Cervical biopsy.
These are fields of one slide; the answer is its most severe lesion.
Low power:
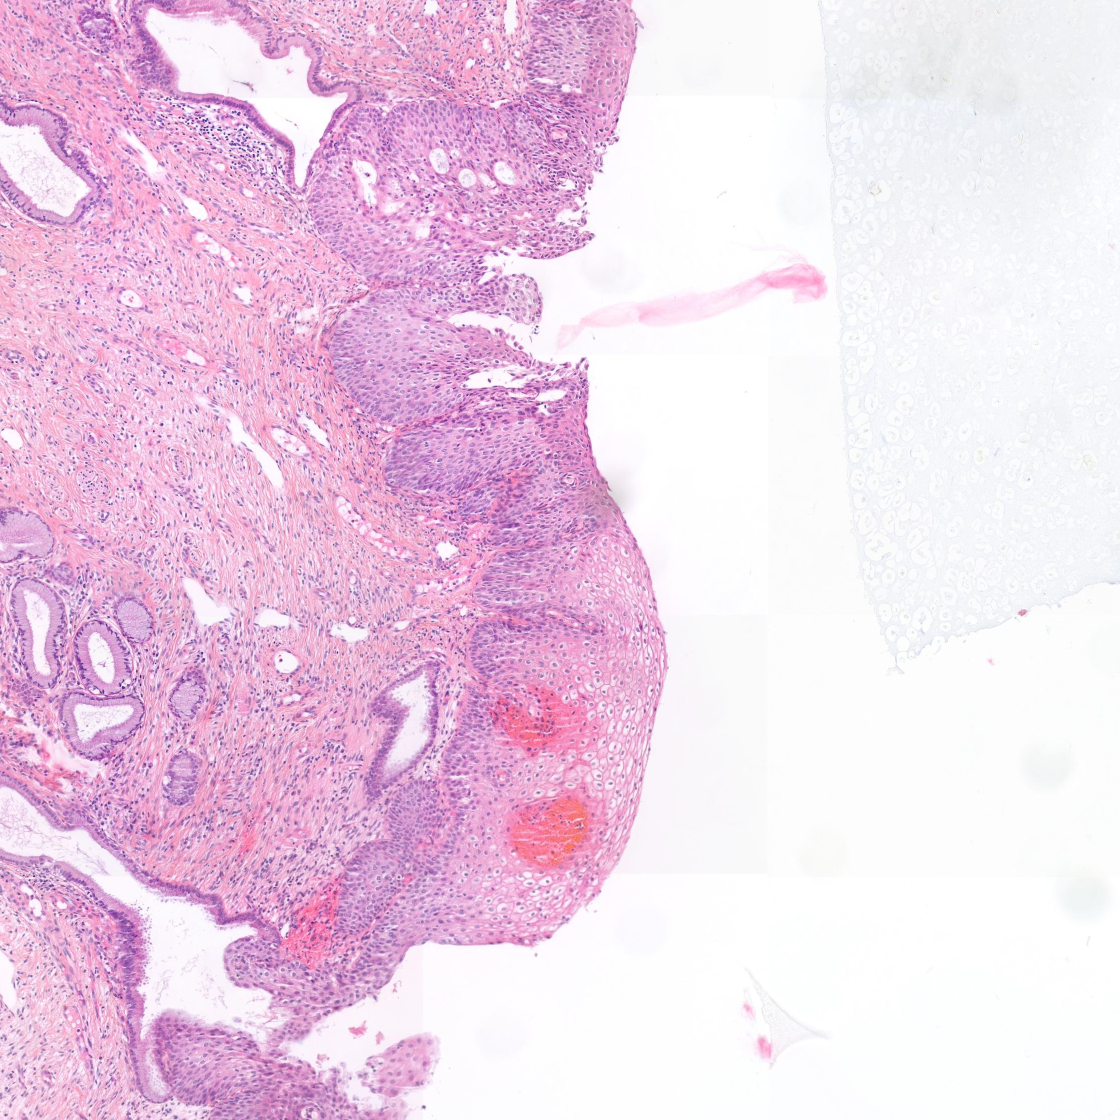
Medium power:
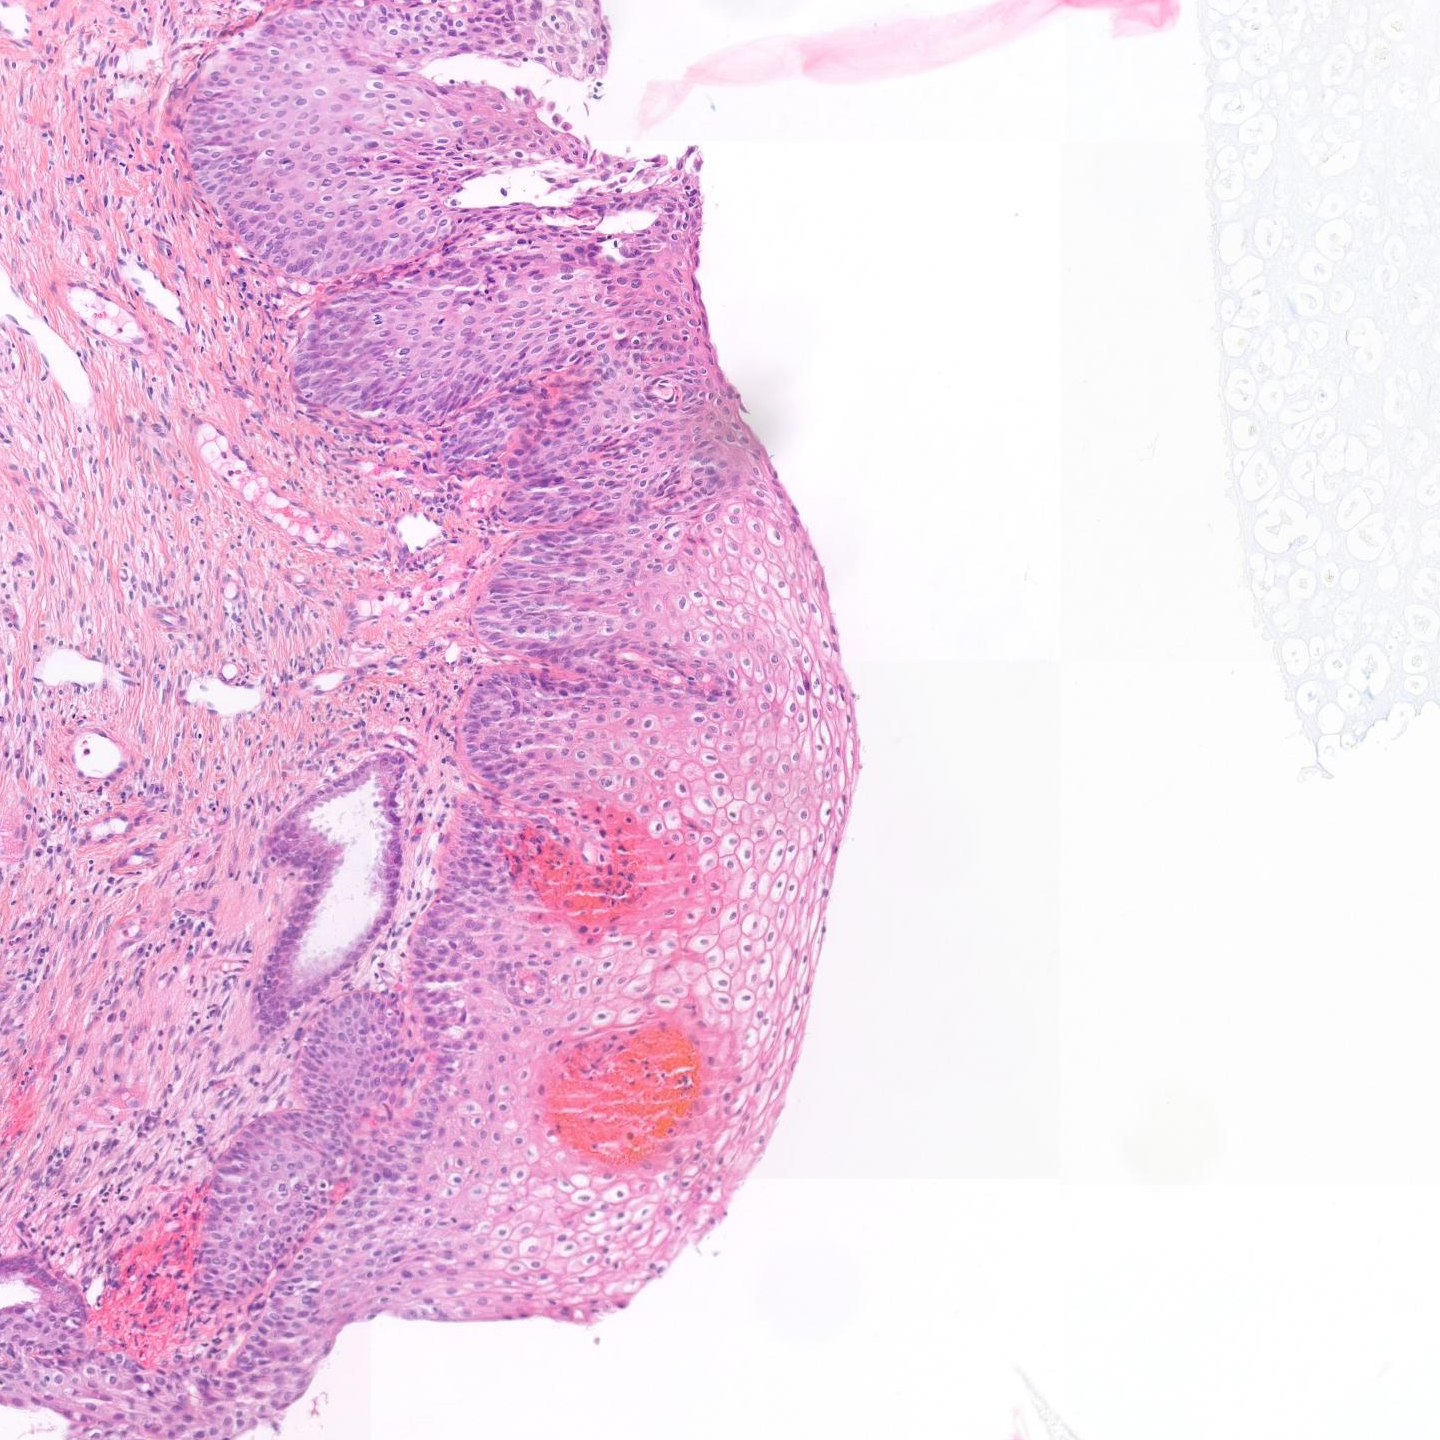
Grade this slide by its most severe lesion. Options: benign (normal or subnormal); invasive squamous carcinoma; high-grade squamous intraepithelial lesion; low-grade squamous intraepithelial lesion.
Low-grade squamous intraepithelial lesion.